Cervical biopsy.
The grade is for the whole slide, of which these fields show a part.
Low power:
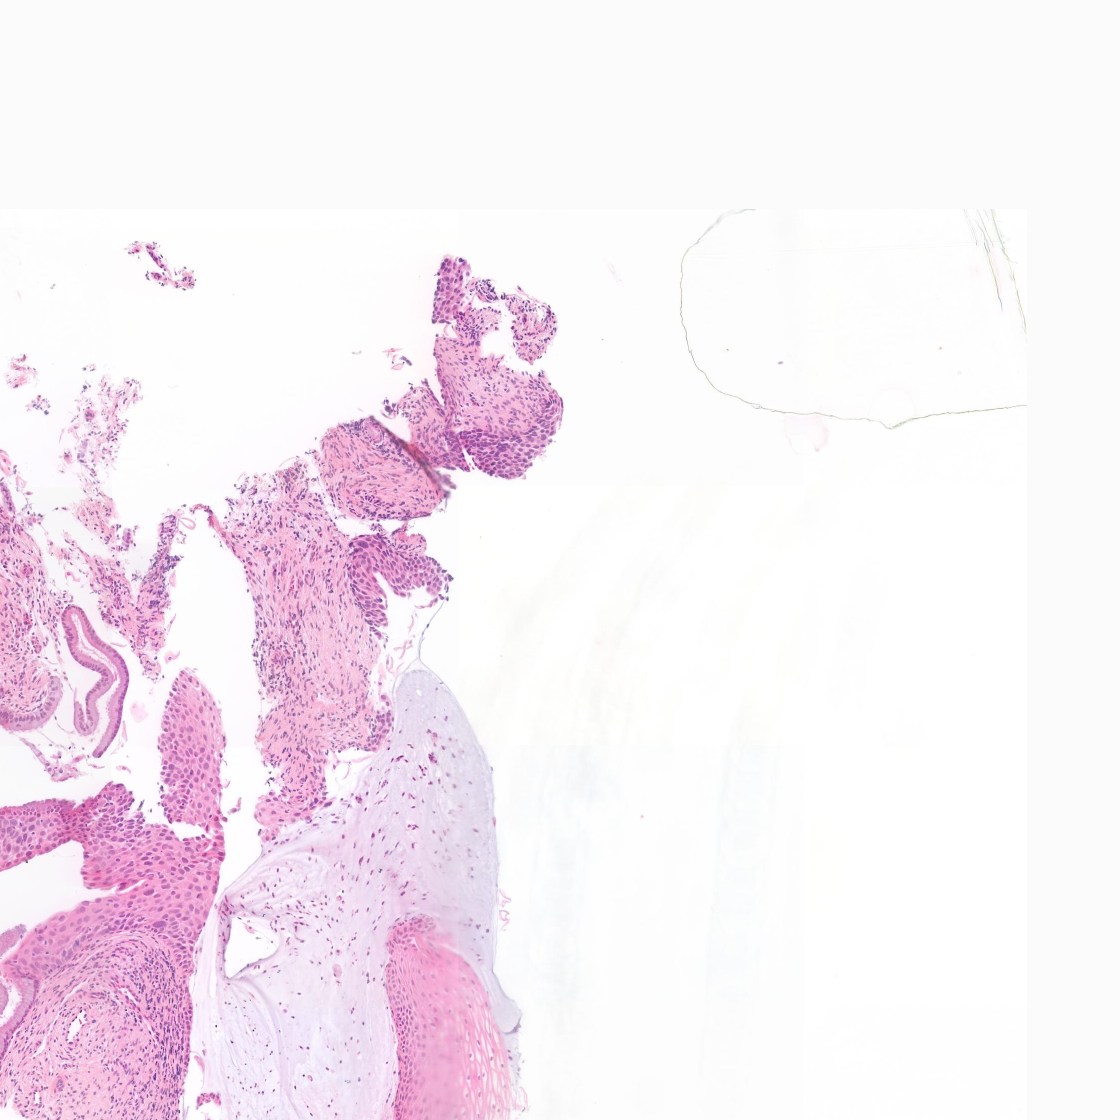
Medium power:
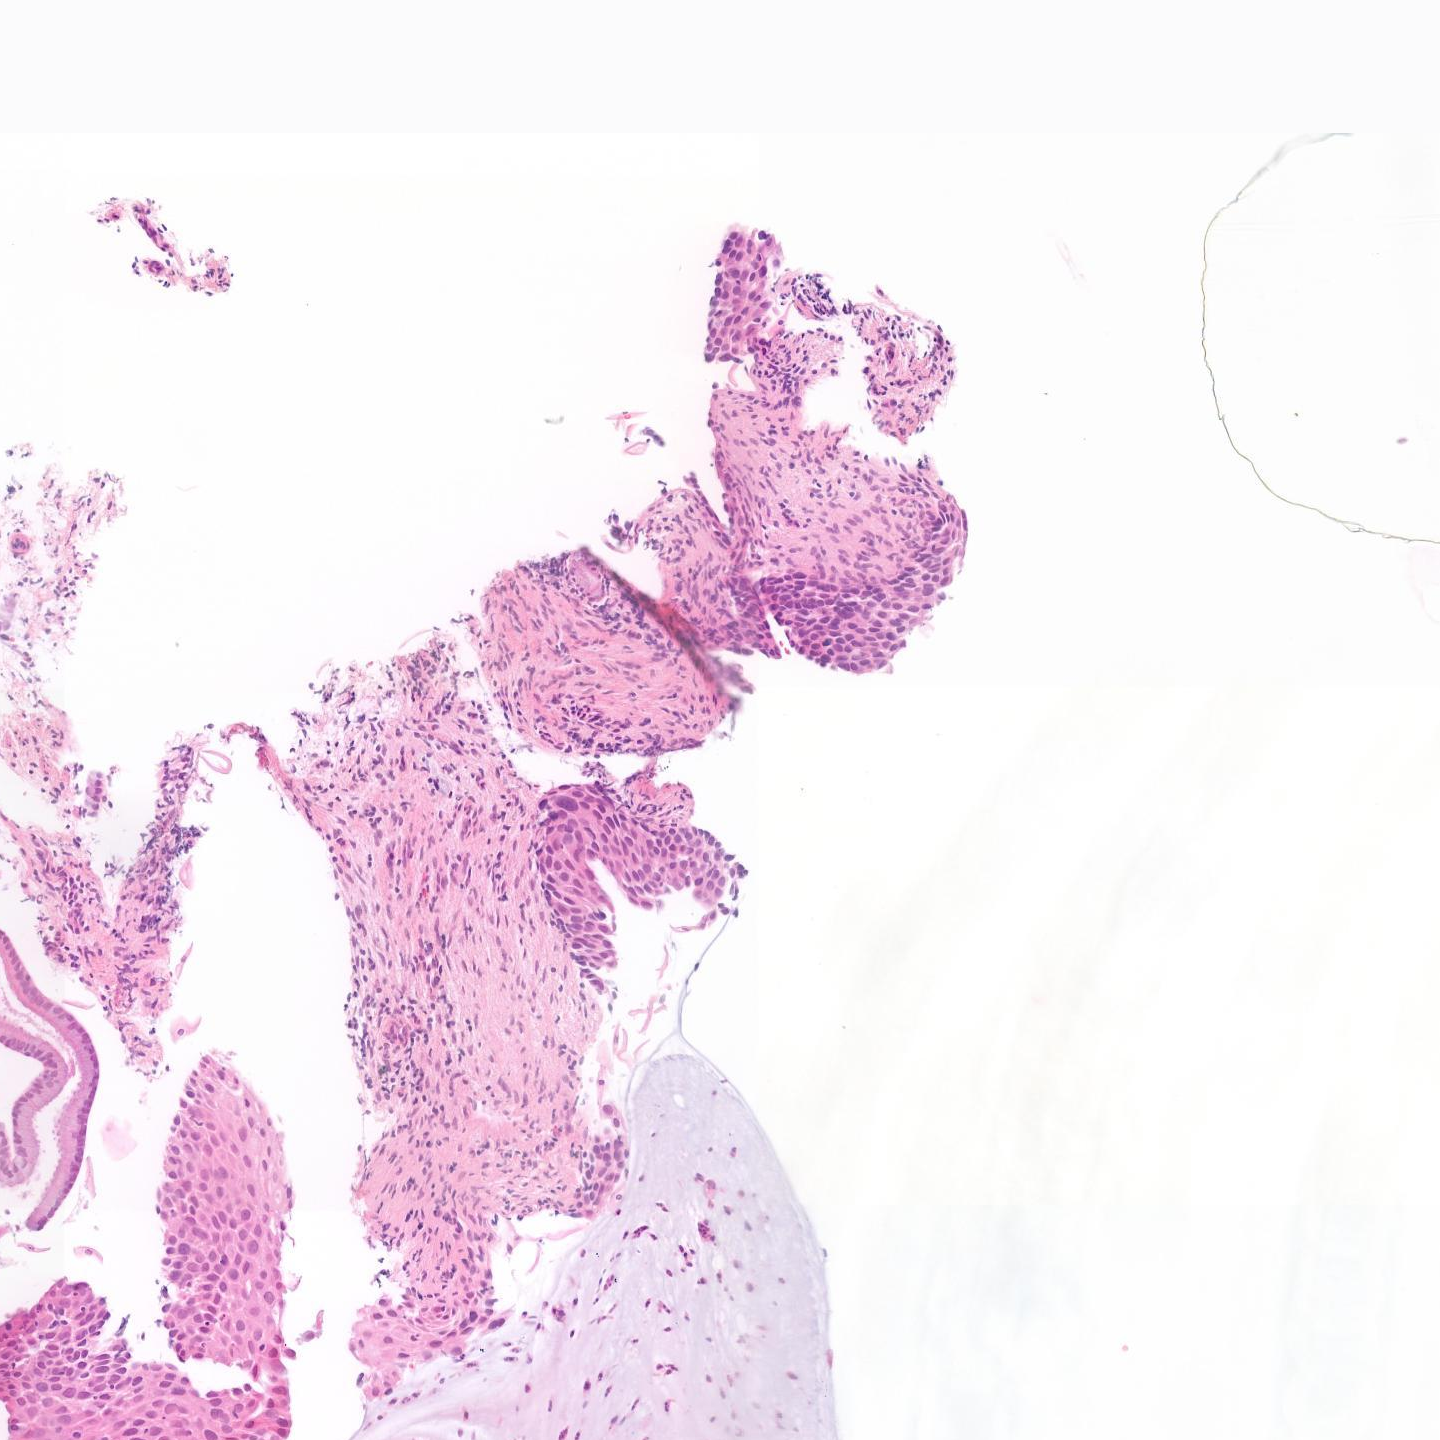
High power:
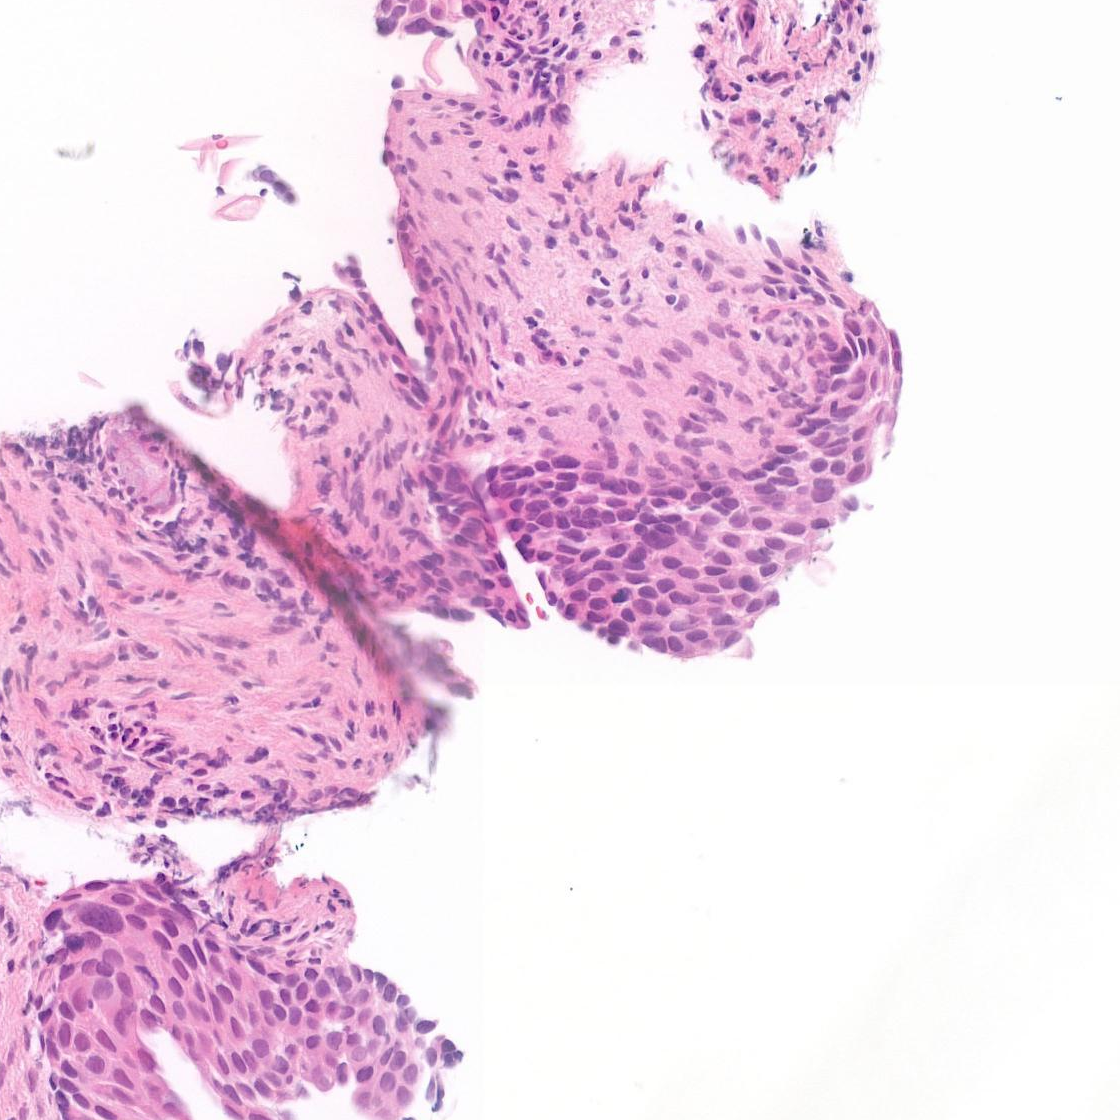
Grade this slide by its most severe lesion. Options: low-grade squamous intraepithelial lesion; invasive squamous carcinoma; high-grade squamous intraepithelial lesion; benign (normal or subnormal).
High-grade squamous intraepithelial lesion.